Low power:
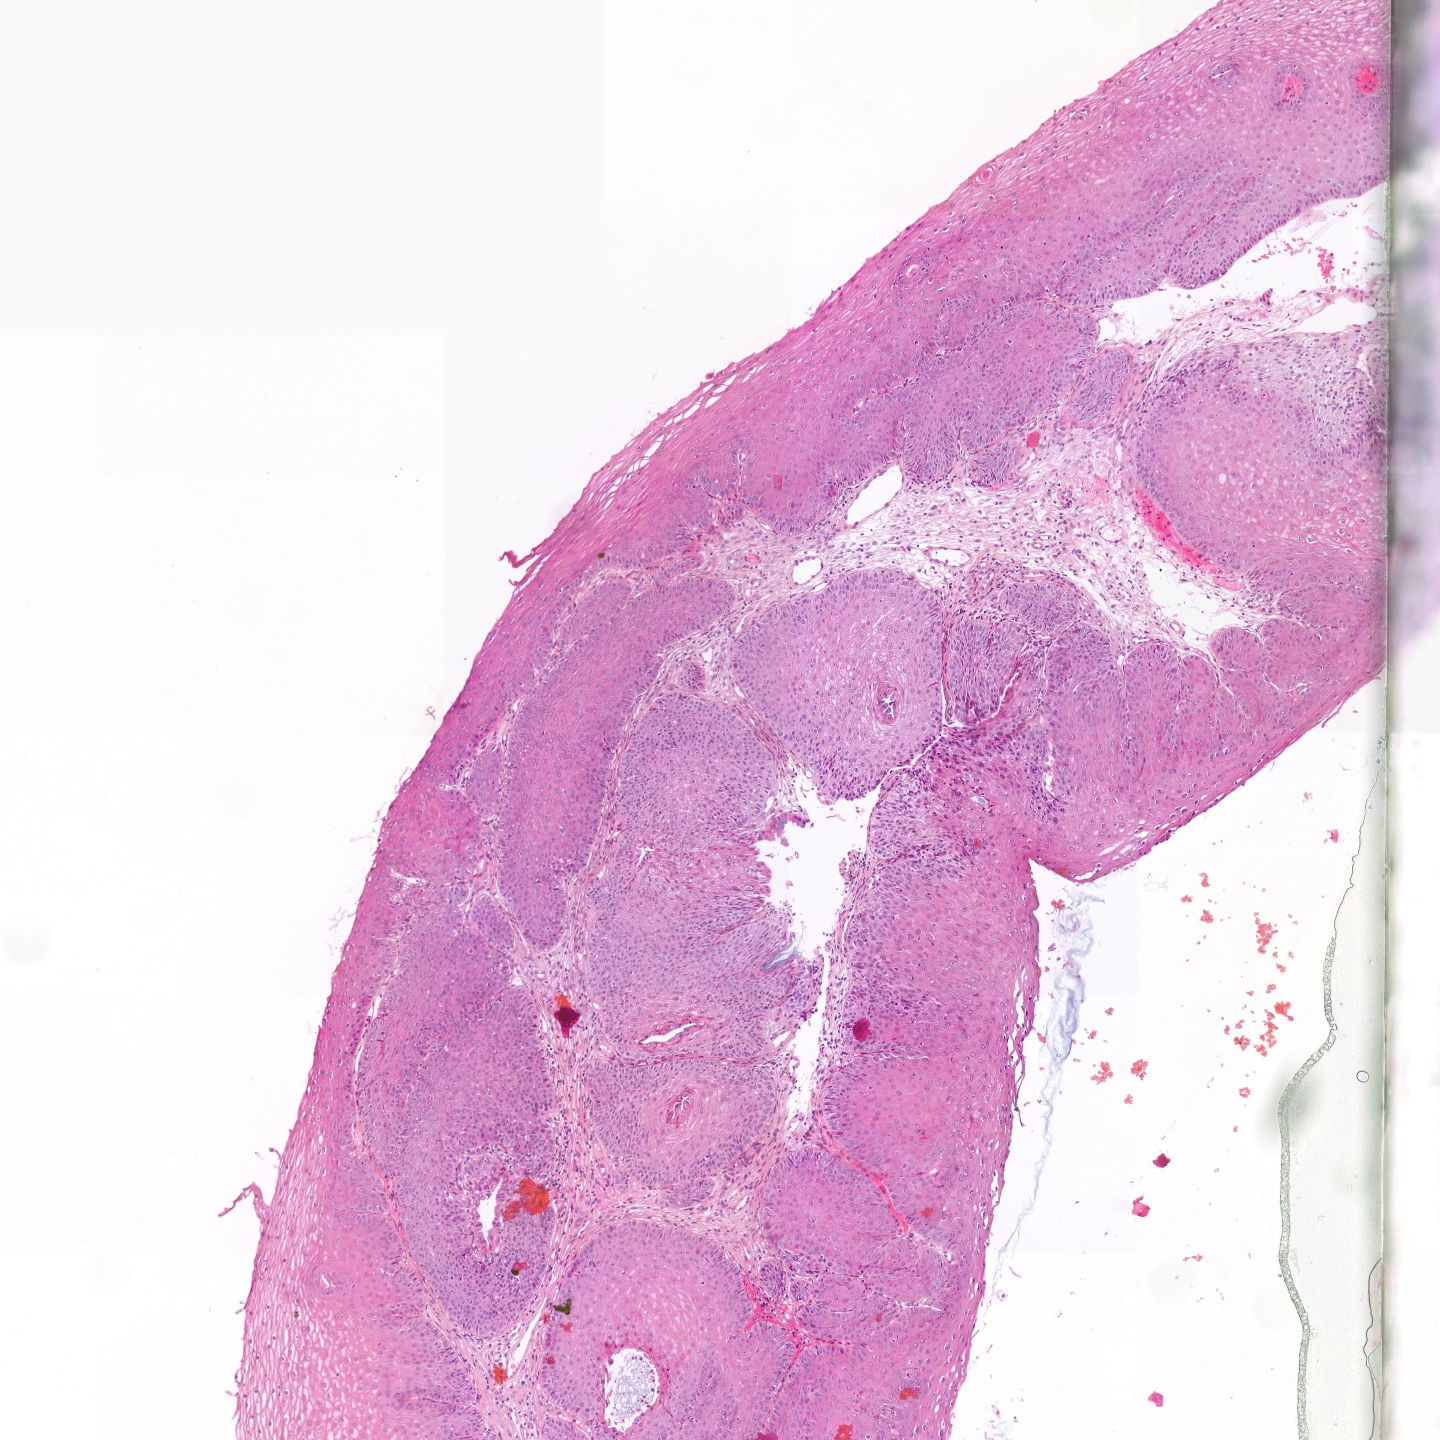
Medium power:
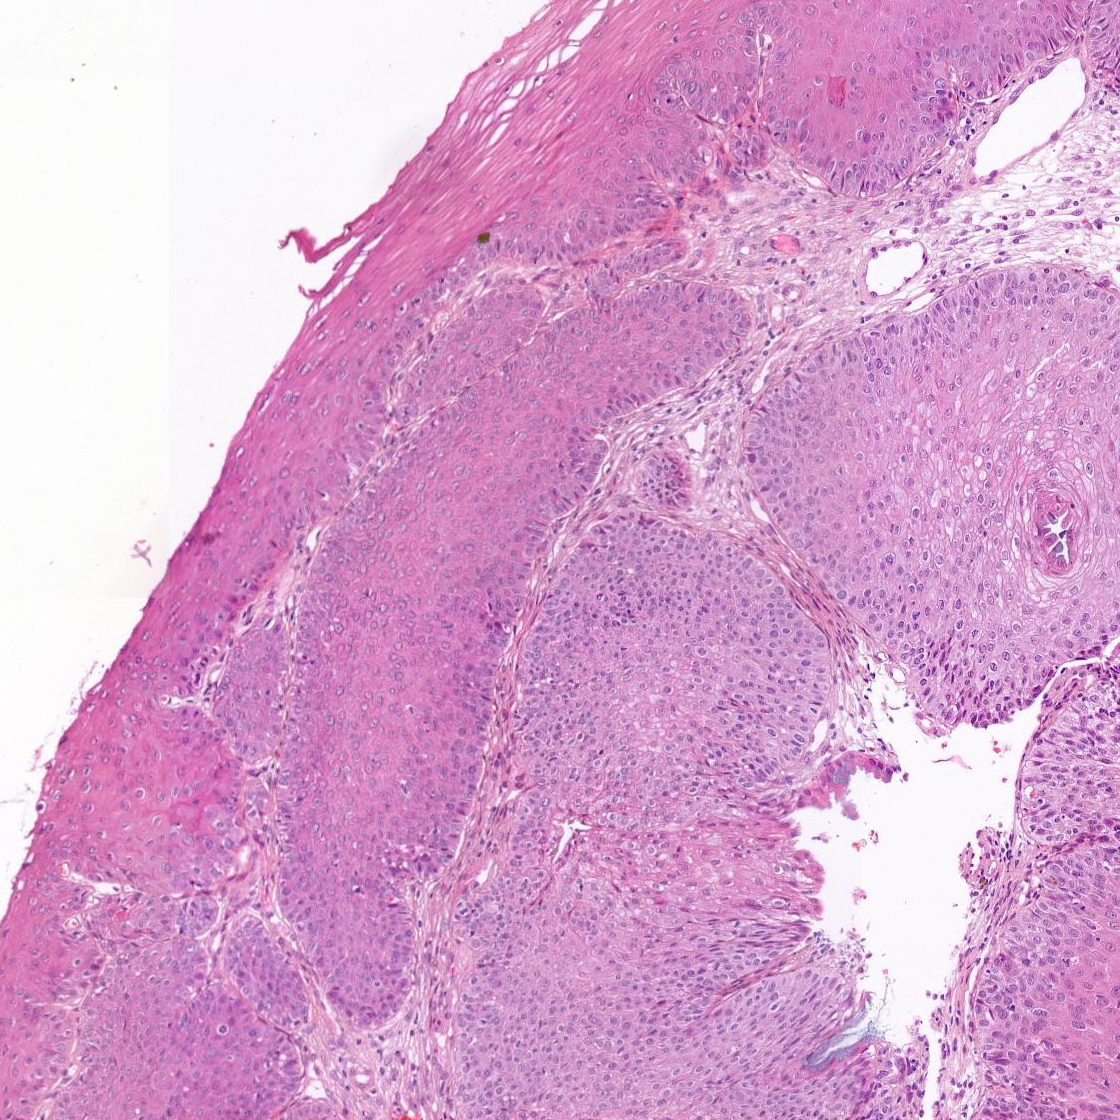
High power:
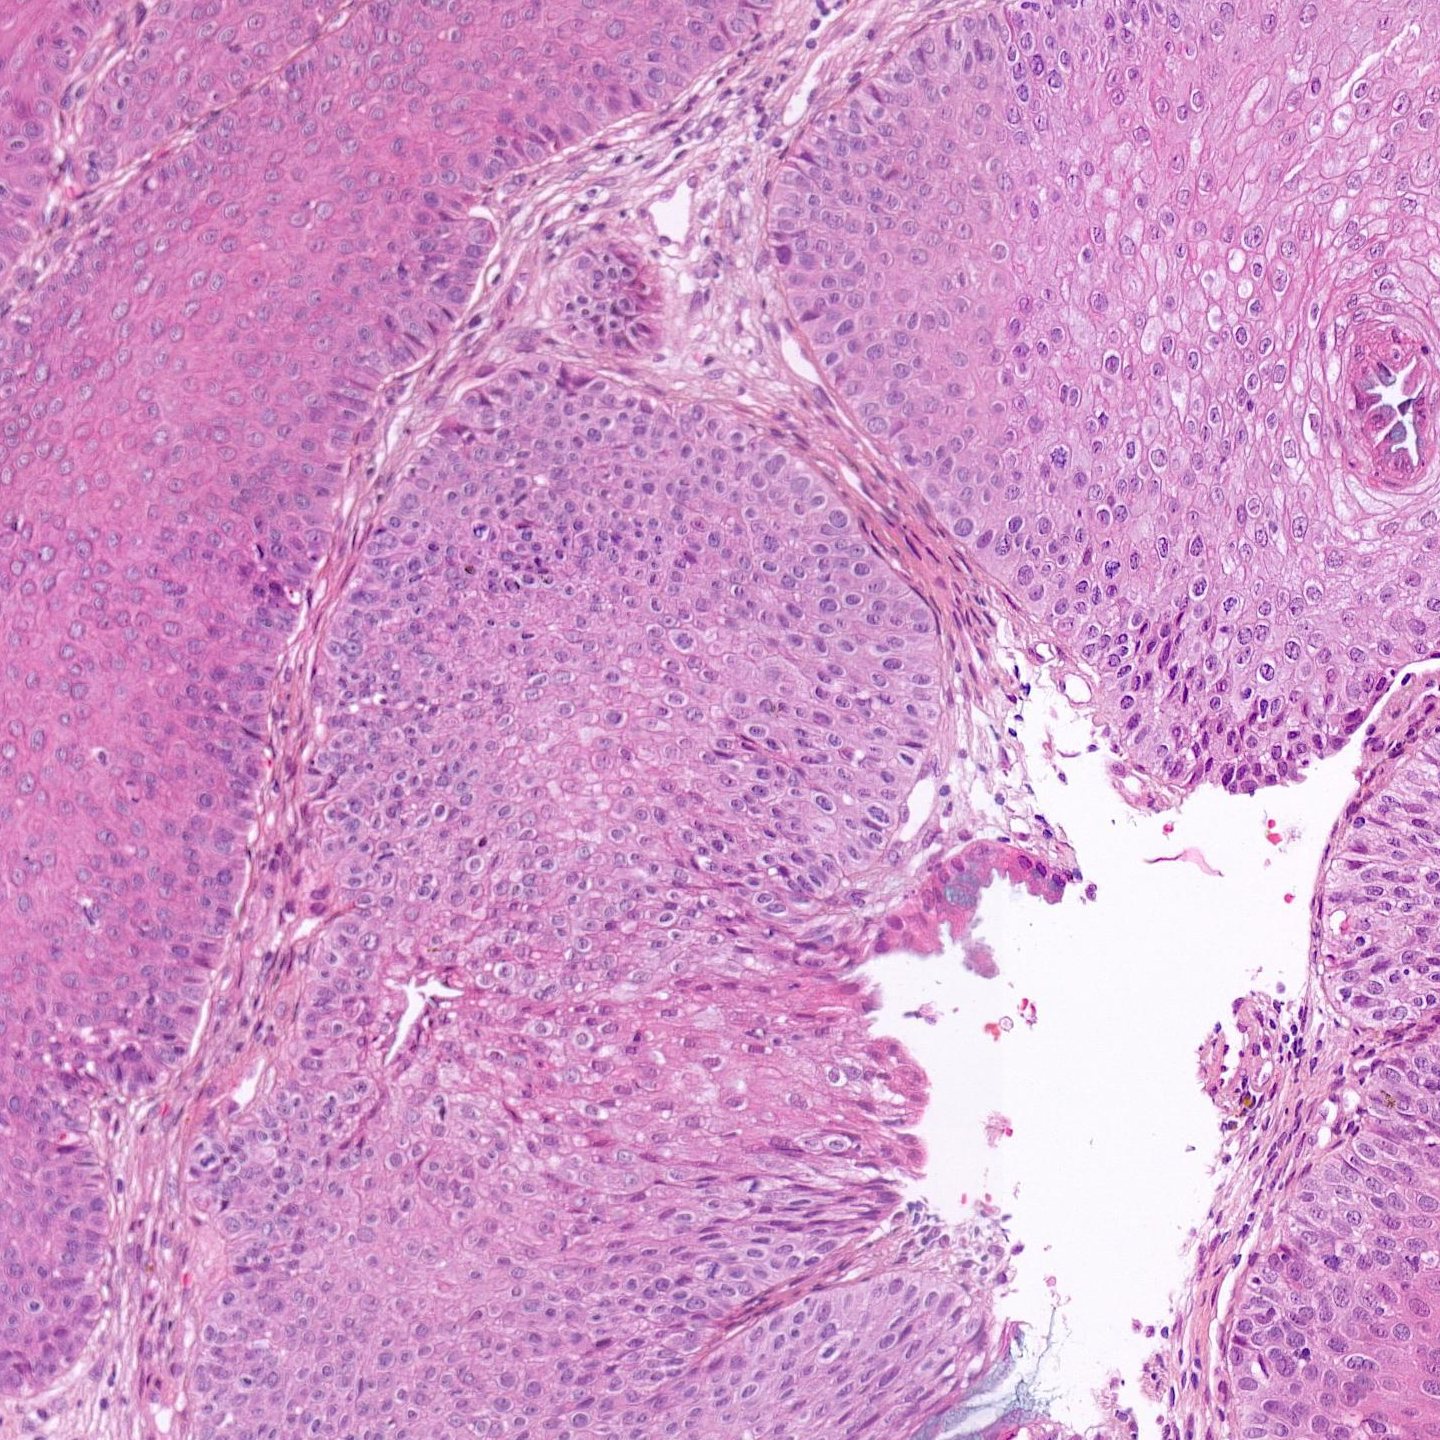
Biopsy of the uterine cervix.
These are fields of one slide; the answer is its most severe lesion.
Most severe finding on the slide: HSIL (high-grade squamous intraepithelial lesion).